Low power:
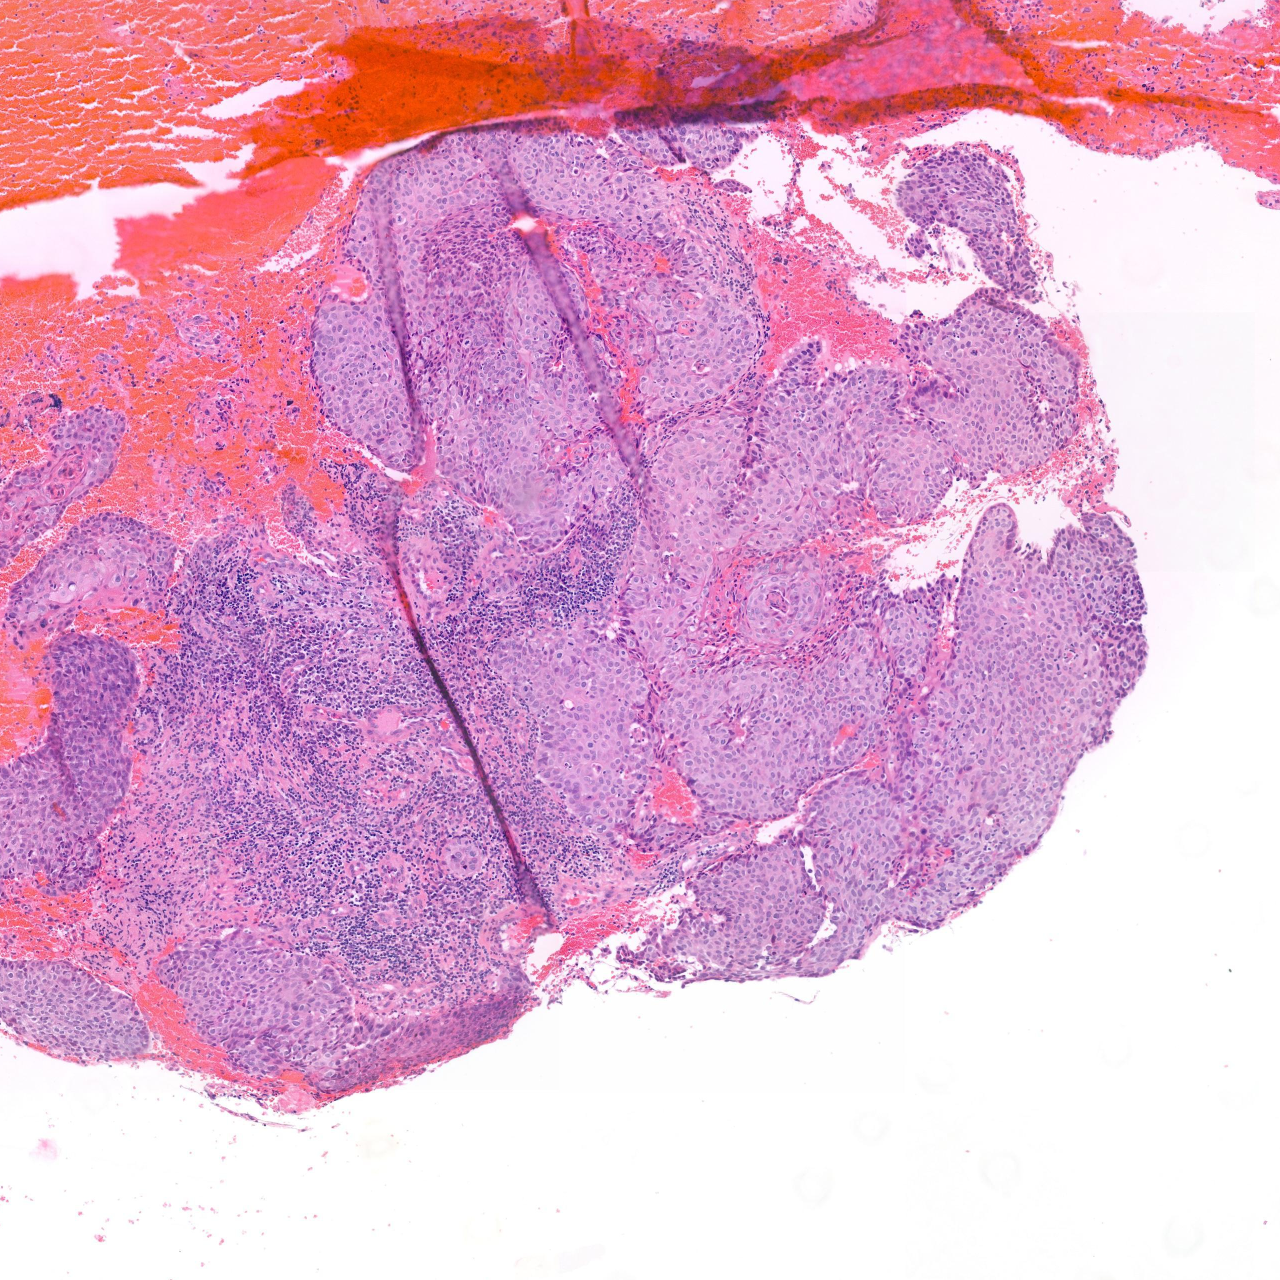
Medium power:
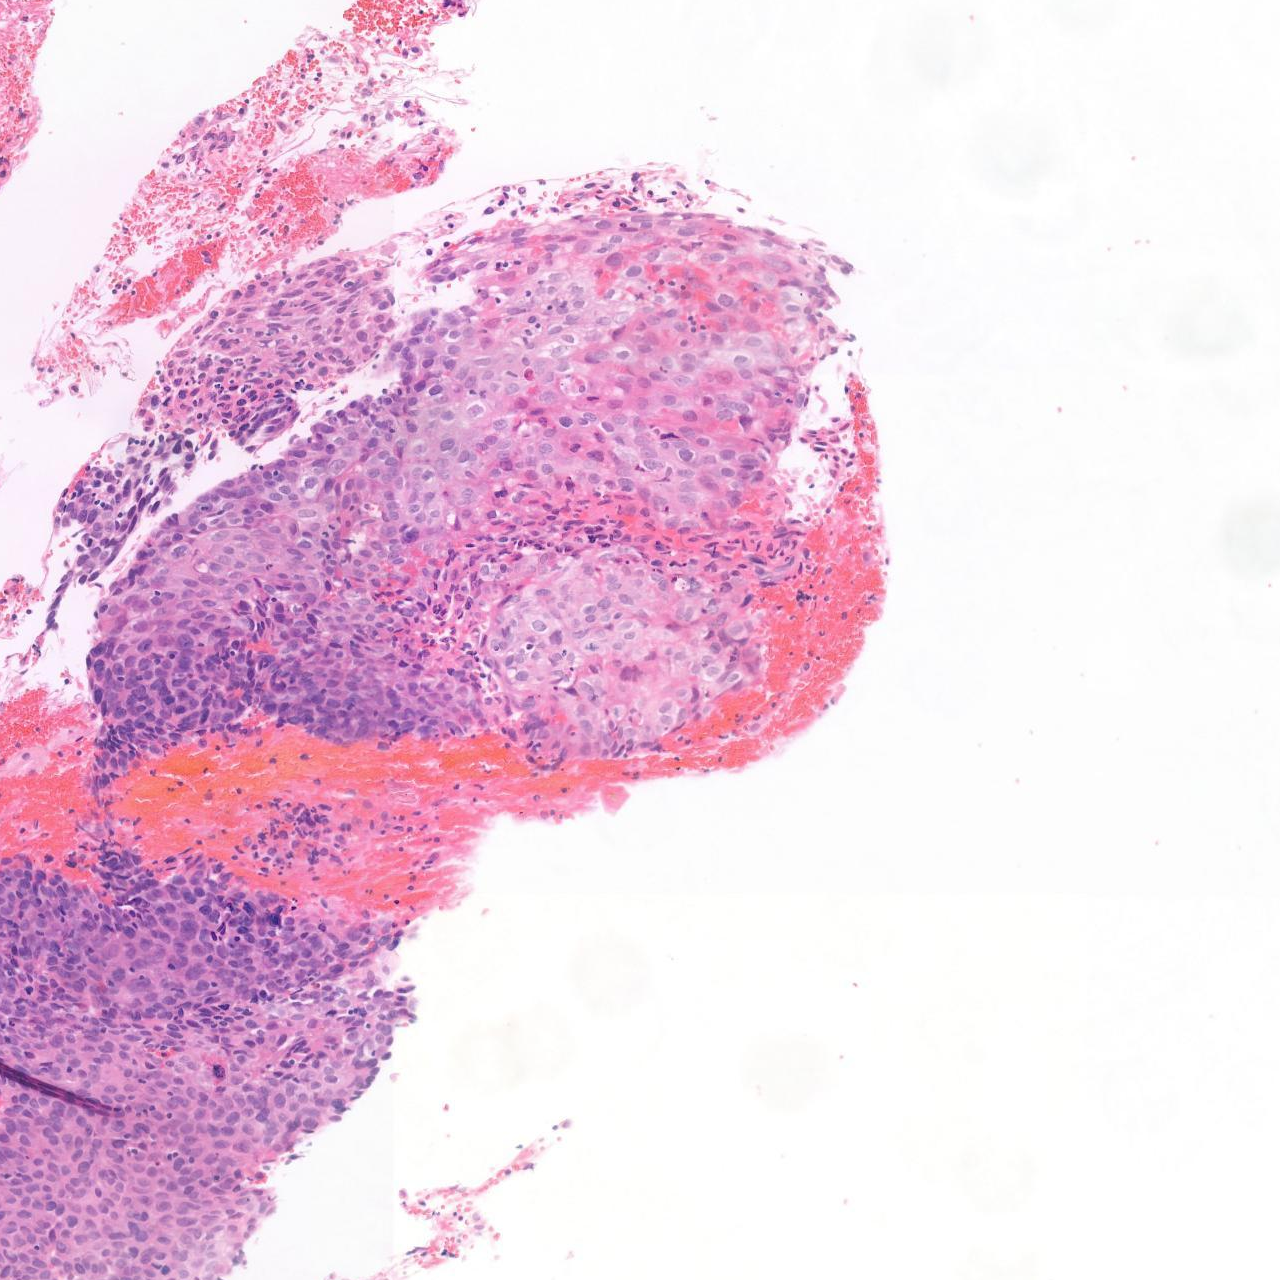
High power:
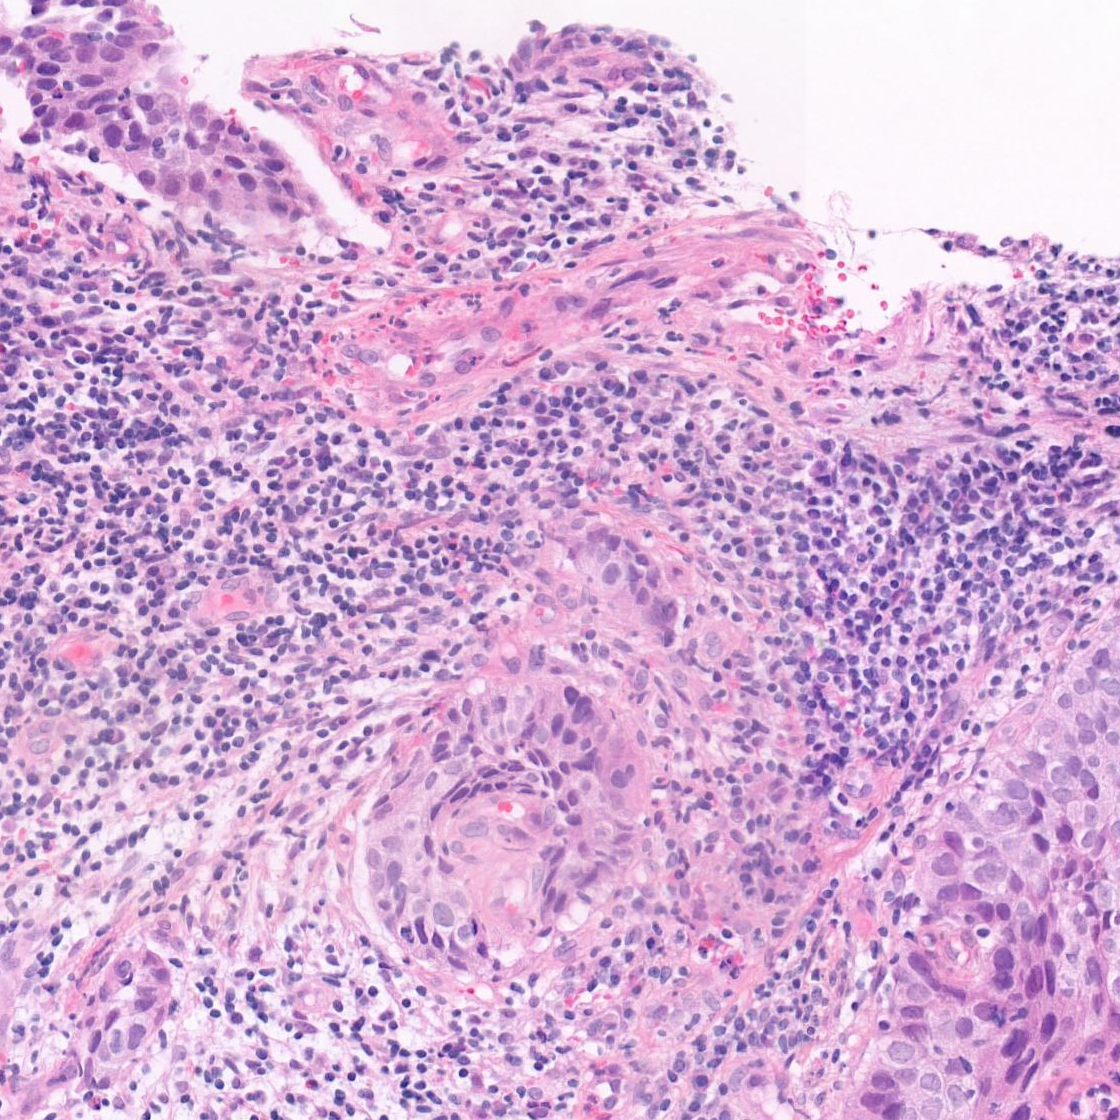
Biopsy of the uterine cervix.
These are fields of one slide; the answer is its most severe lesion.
Most severe finding on the slide: invasive squamous carcinoma.